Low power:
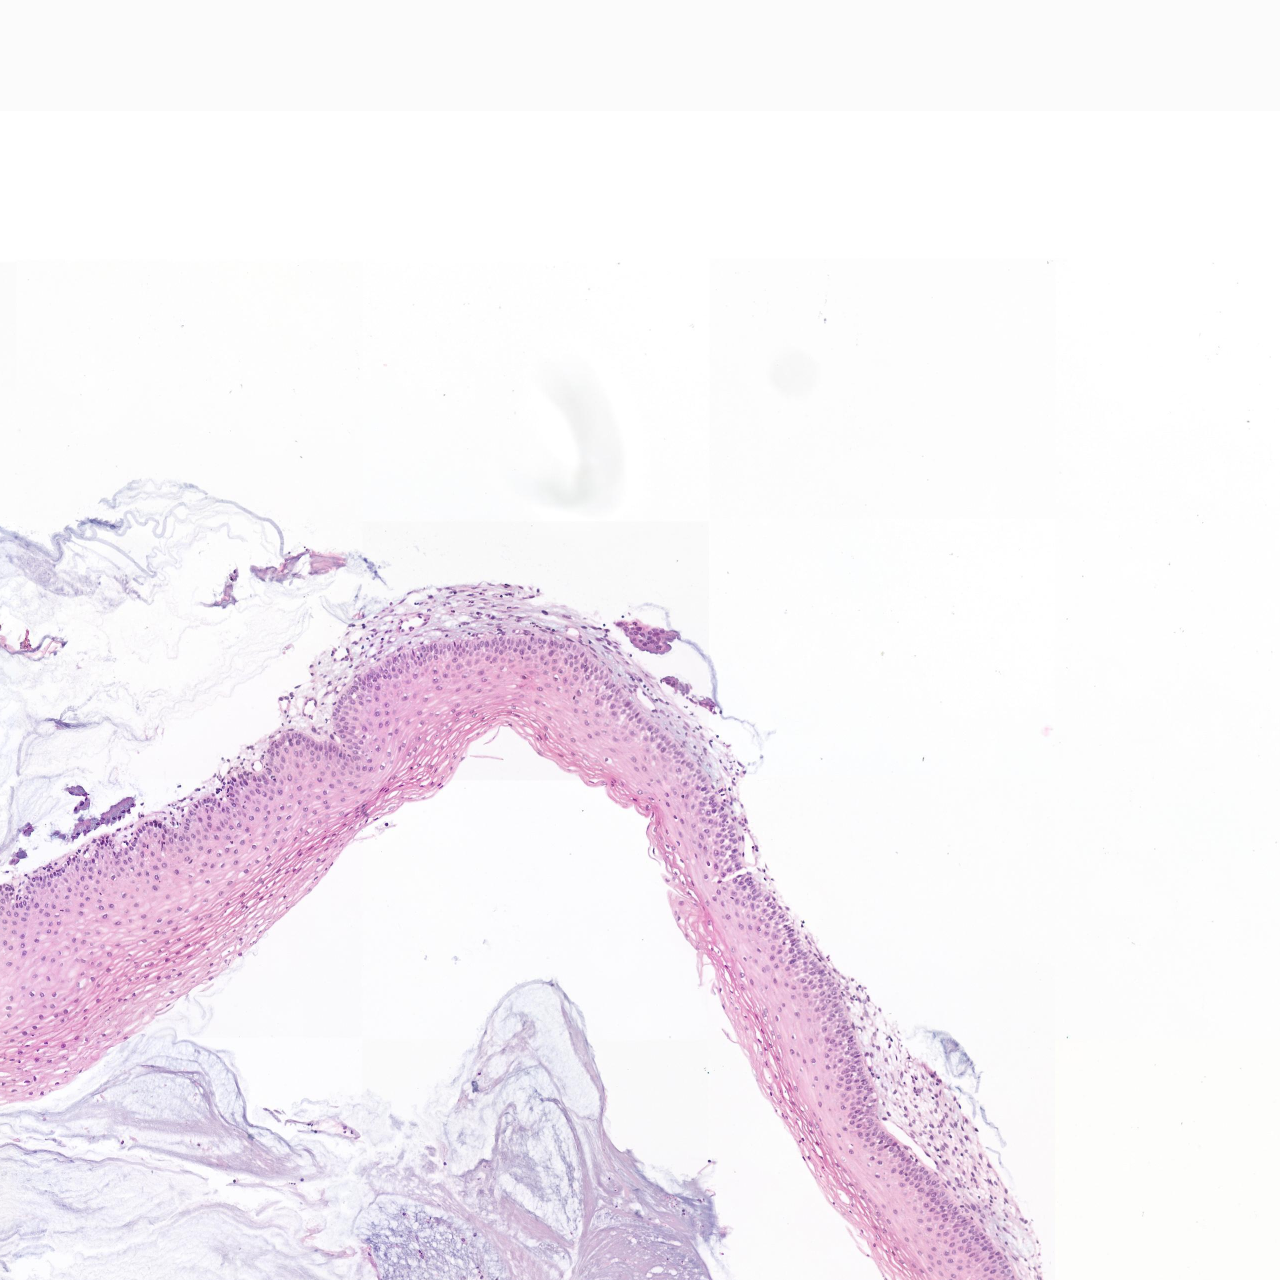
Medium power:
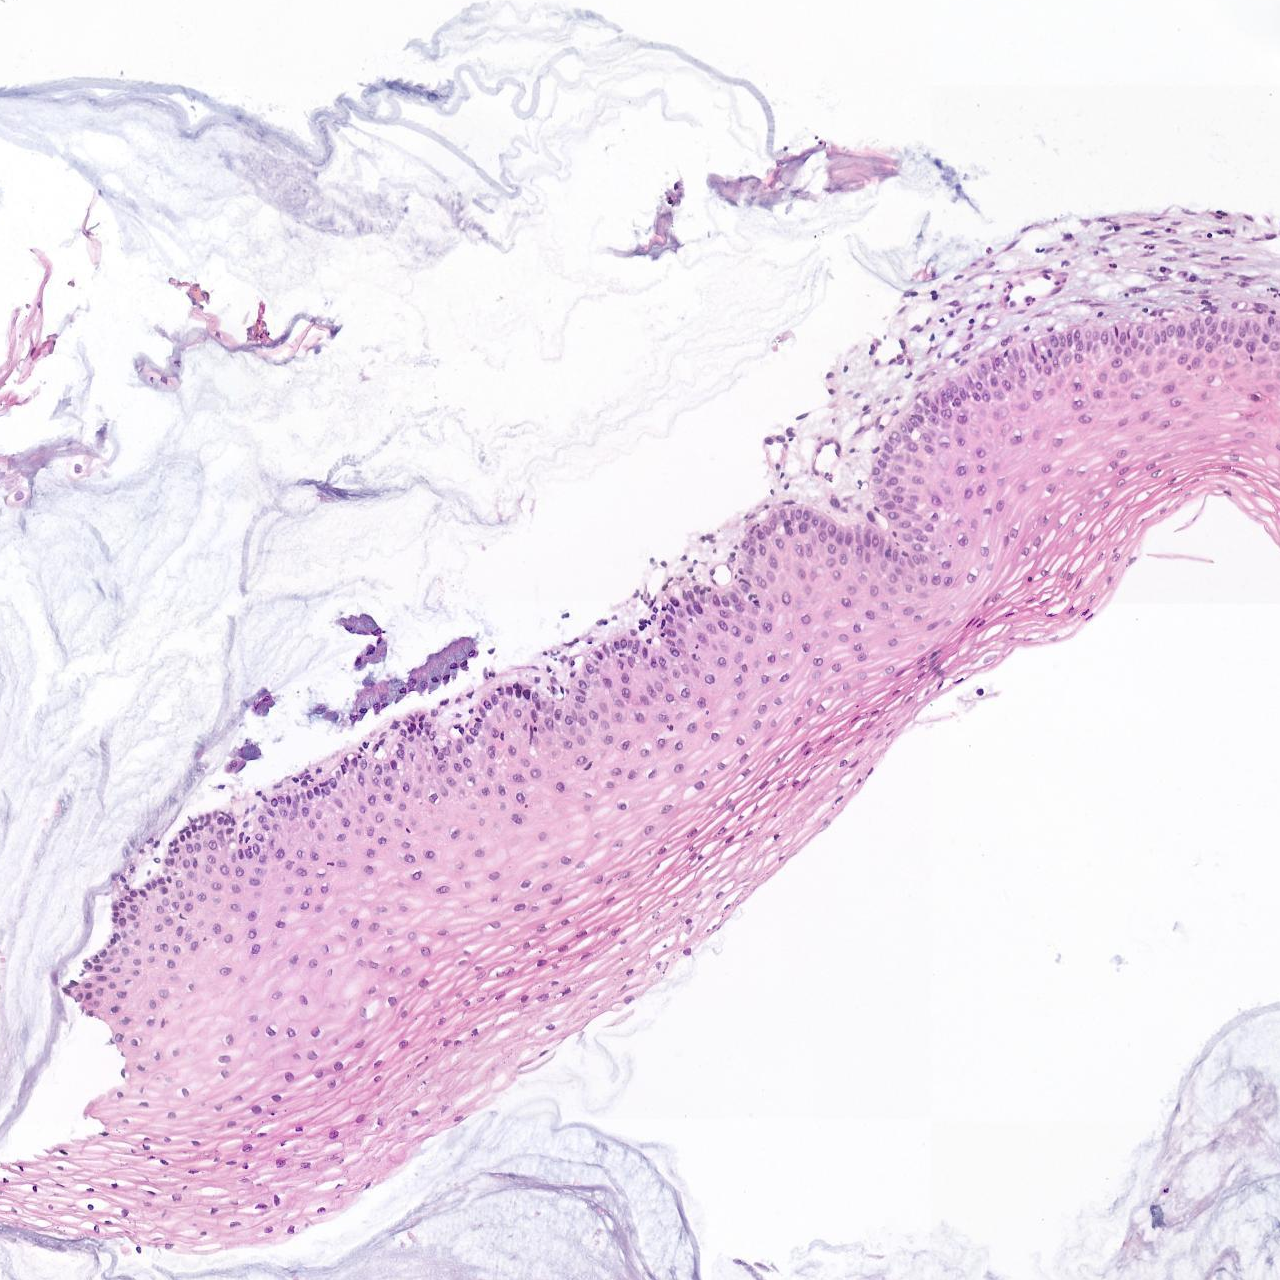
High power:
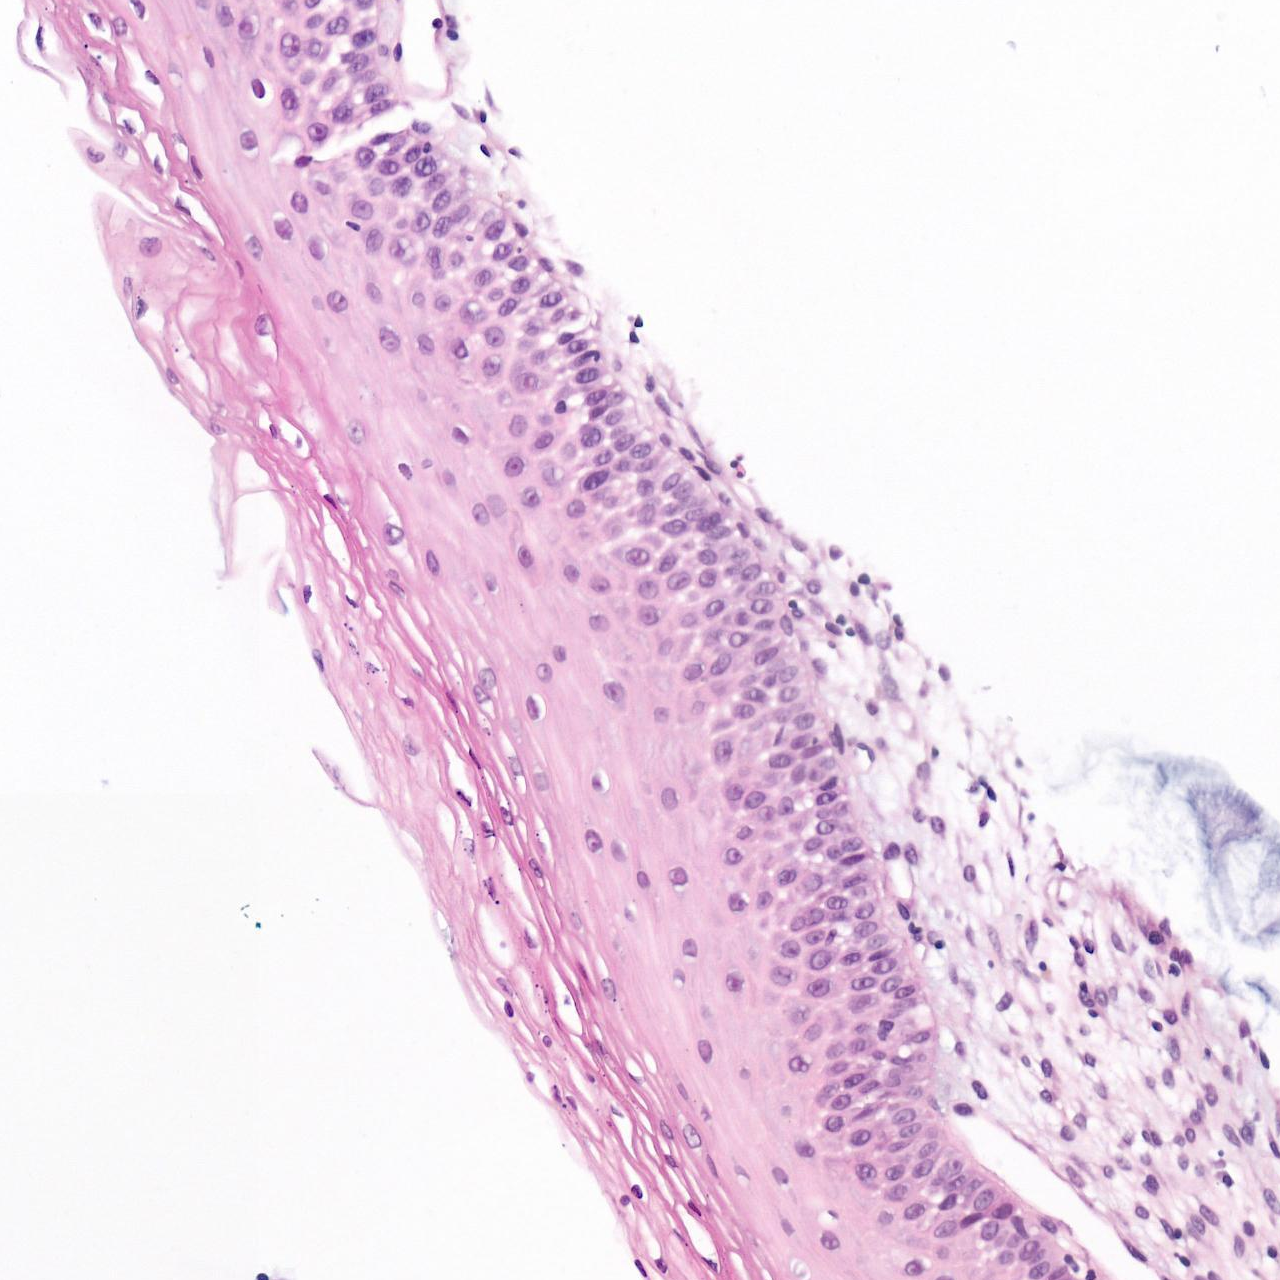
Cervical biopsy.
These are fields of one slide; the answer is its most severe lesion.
Slide grade: benign (normal or subnormal).